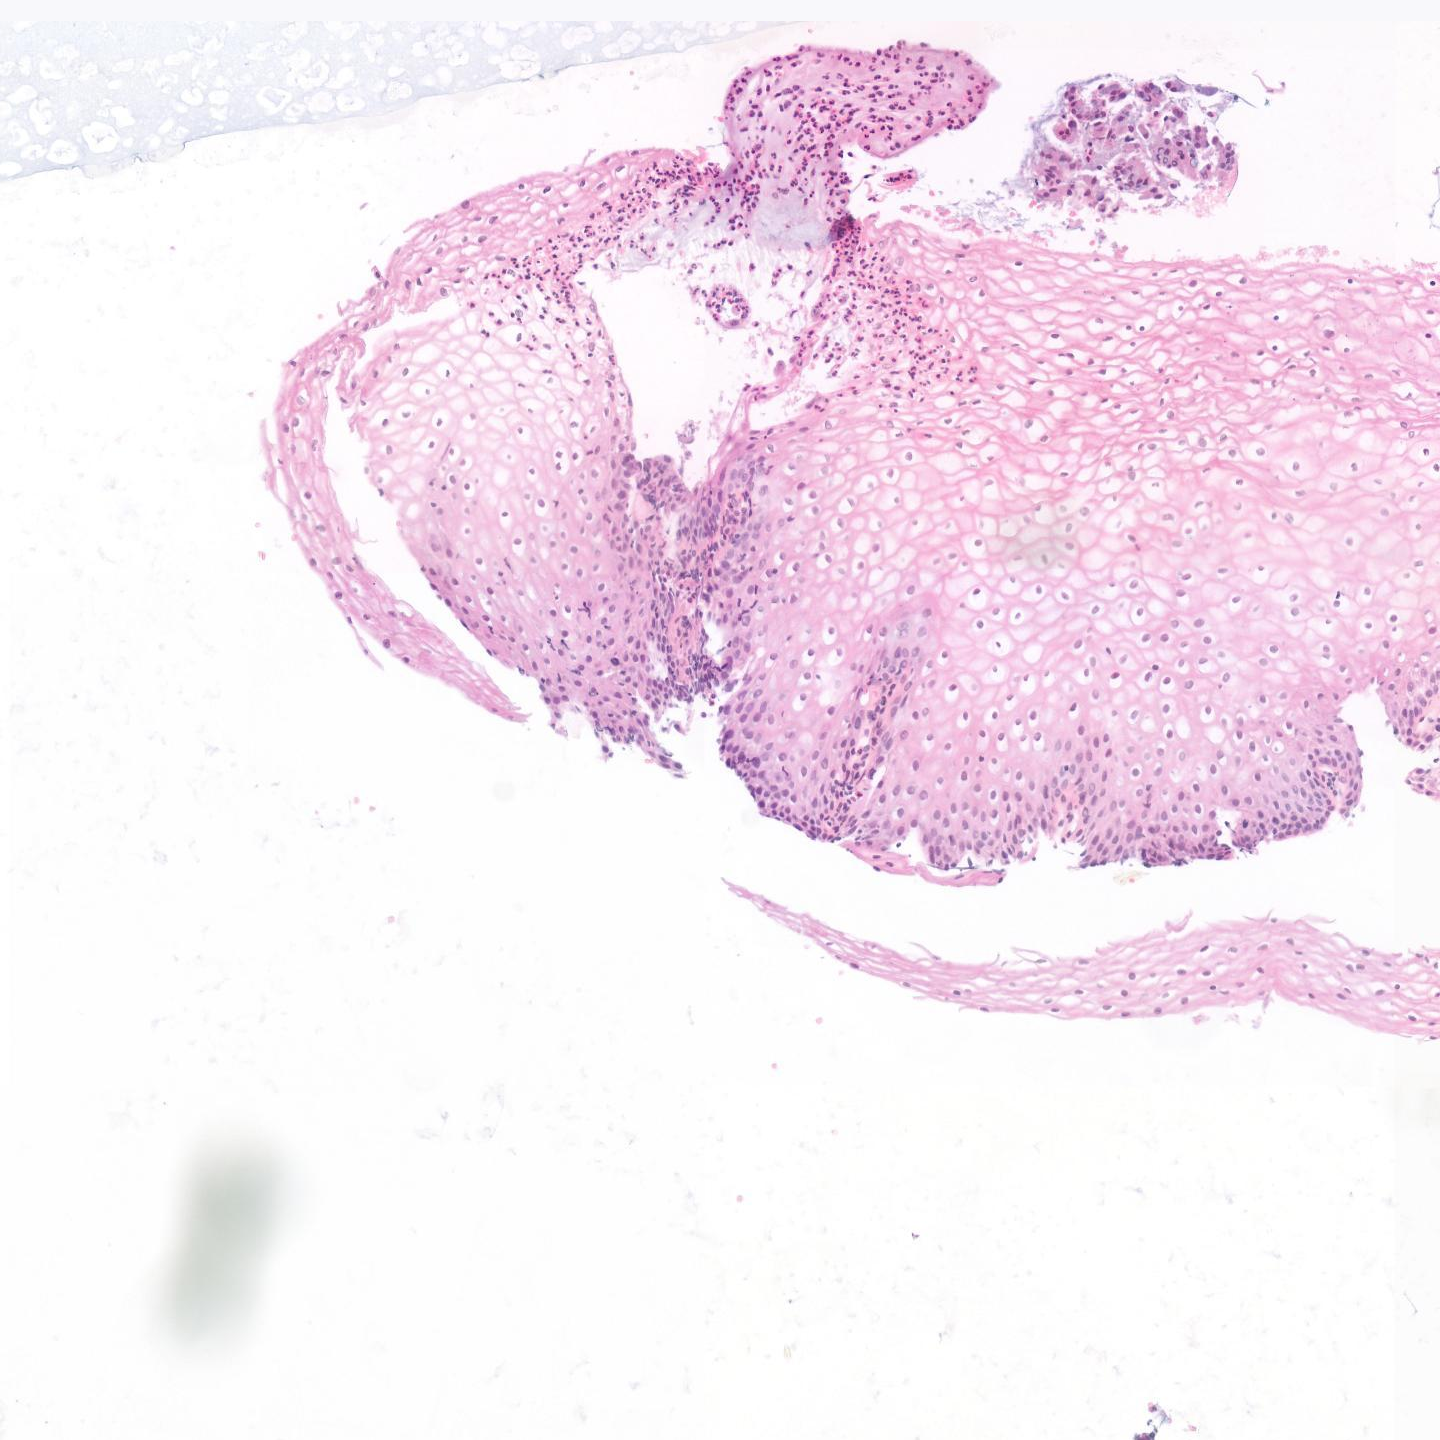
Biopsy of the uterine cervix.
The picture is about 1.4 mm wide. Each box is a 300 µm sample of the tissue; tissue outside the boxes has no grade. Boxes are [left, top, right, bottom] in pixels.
Benign (normal or subnormal): [945, 706, 1255, 1015]